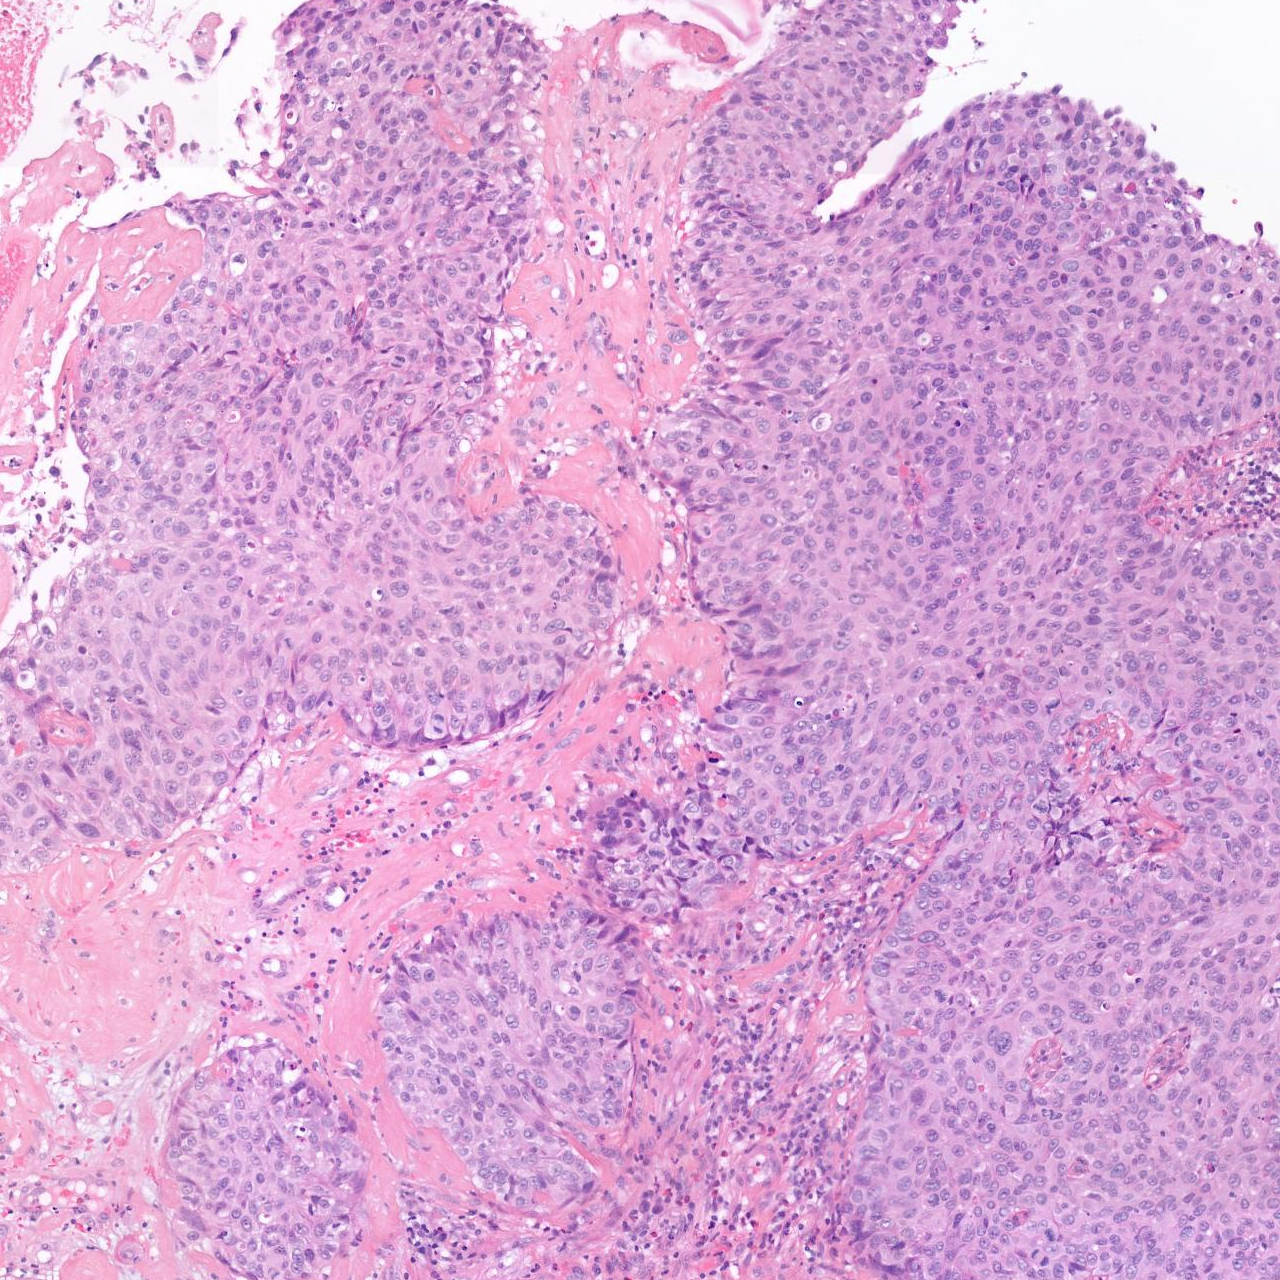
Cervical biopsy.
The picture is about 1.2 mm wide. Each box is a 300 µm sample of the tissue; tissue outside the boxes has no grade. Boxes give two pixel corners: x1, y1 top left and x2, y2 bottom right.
Invasive squamous carcinoma: x1=503 y1=776 x2=813 y2=1086